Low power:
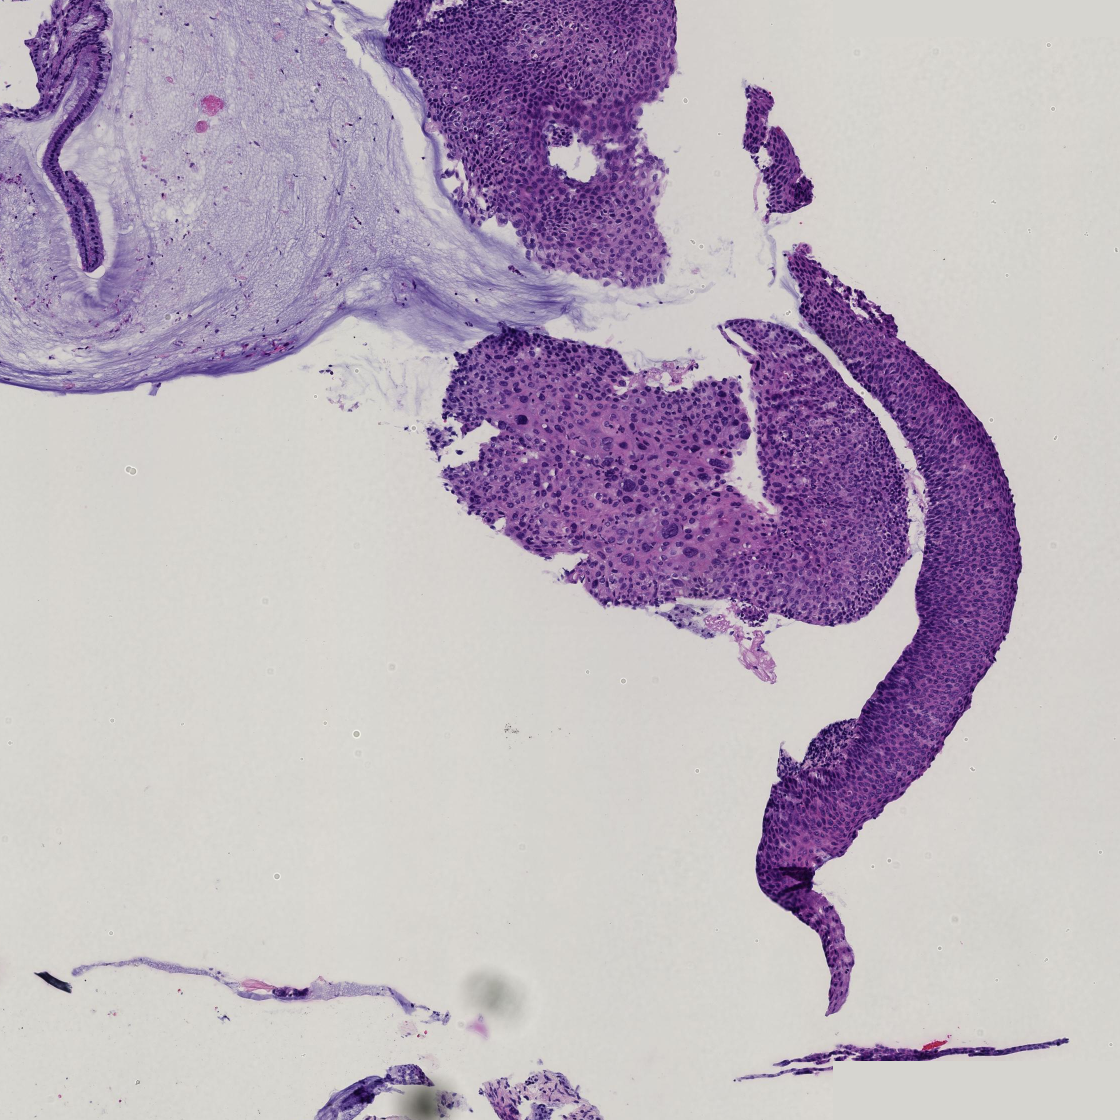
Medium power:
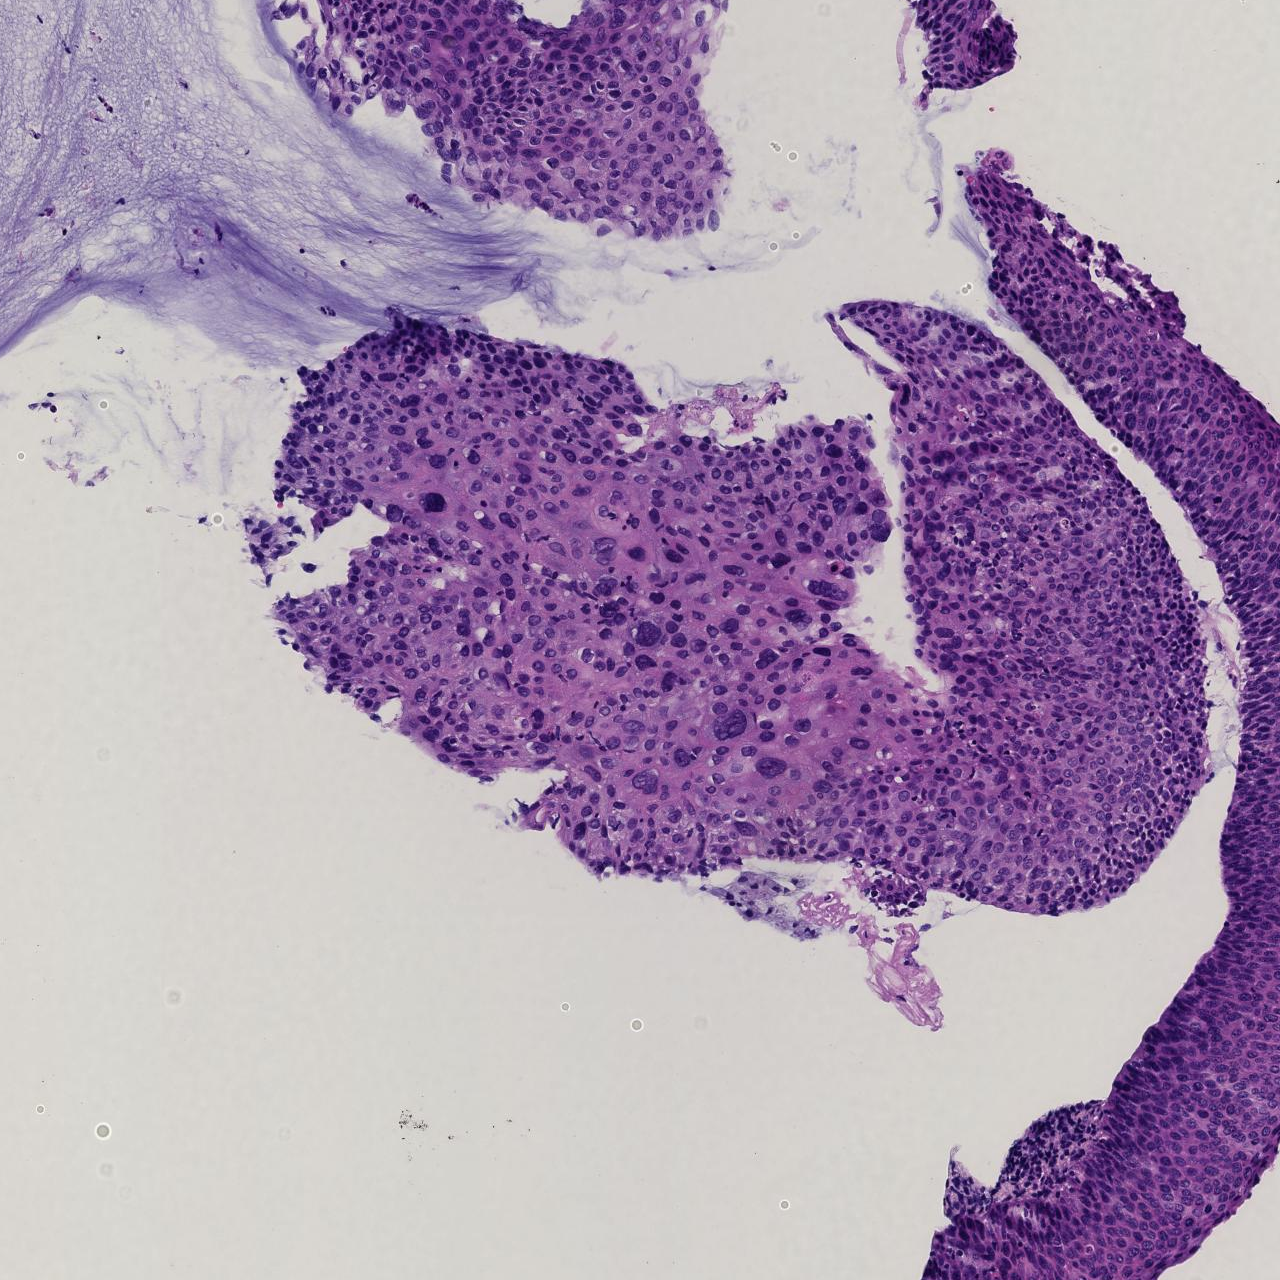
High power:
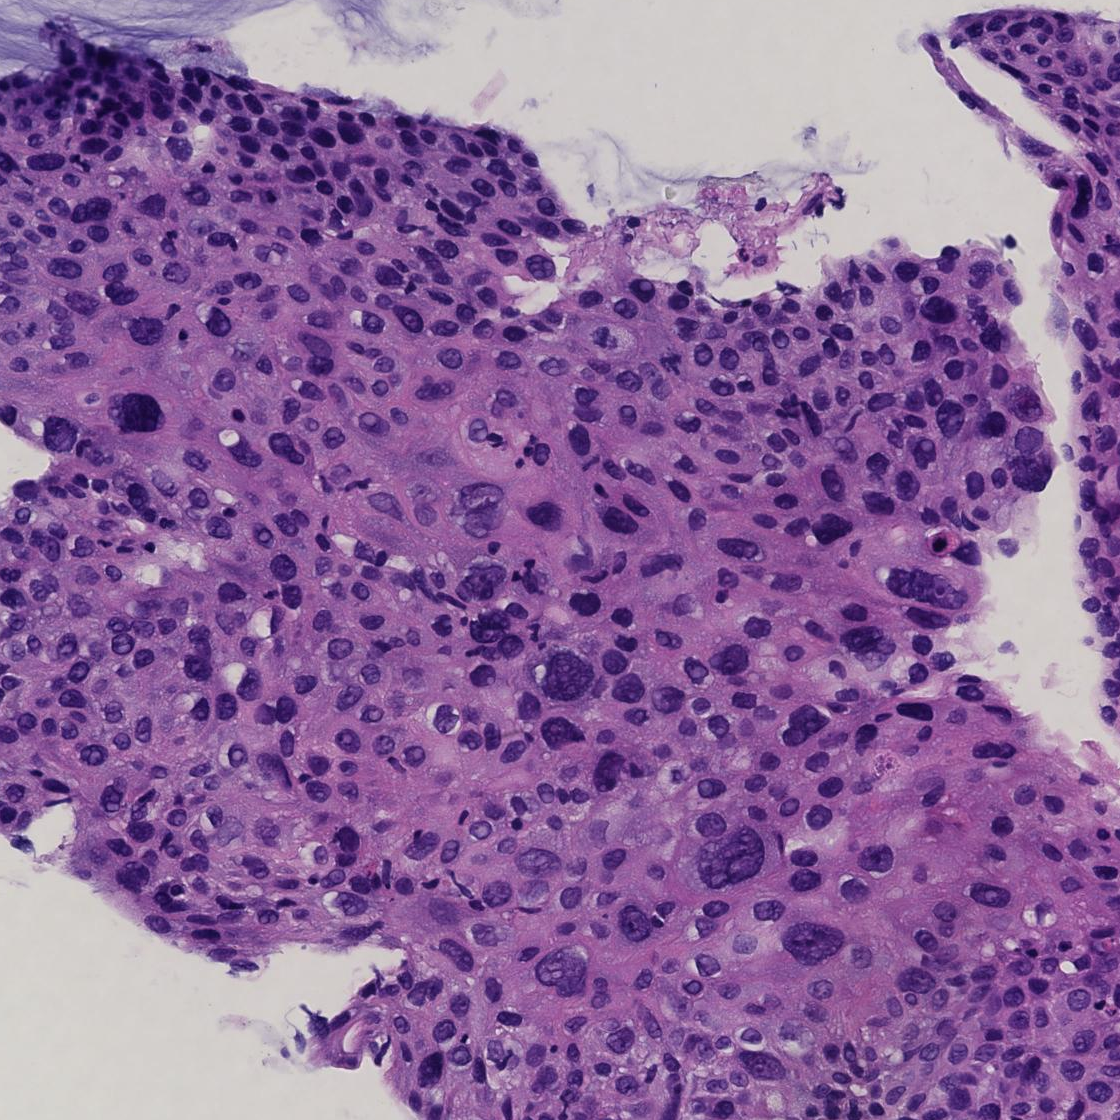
Cervical biopsy.
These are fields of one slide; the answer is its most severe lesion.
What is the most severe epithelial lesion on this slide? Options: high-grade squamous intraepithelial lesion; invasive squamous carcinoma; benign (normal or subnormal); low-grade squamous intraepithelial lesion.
High-grade squamous intraepithelial lesion.